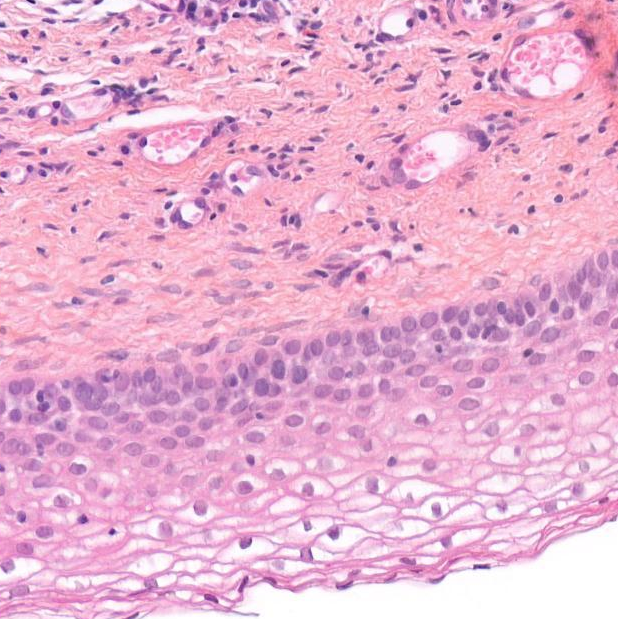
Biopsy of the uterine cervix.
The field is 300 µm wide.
Benign.